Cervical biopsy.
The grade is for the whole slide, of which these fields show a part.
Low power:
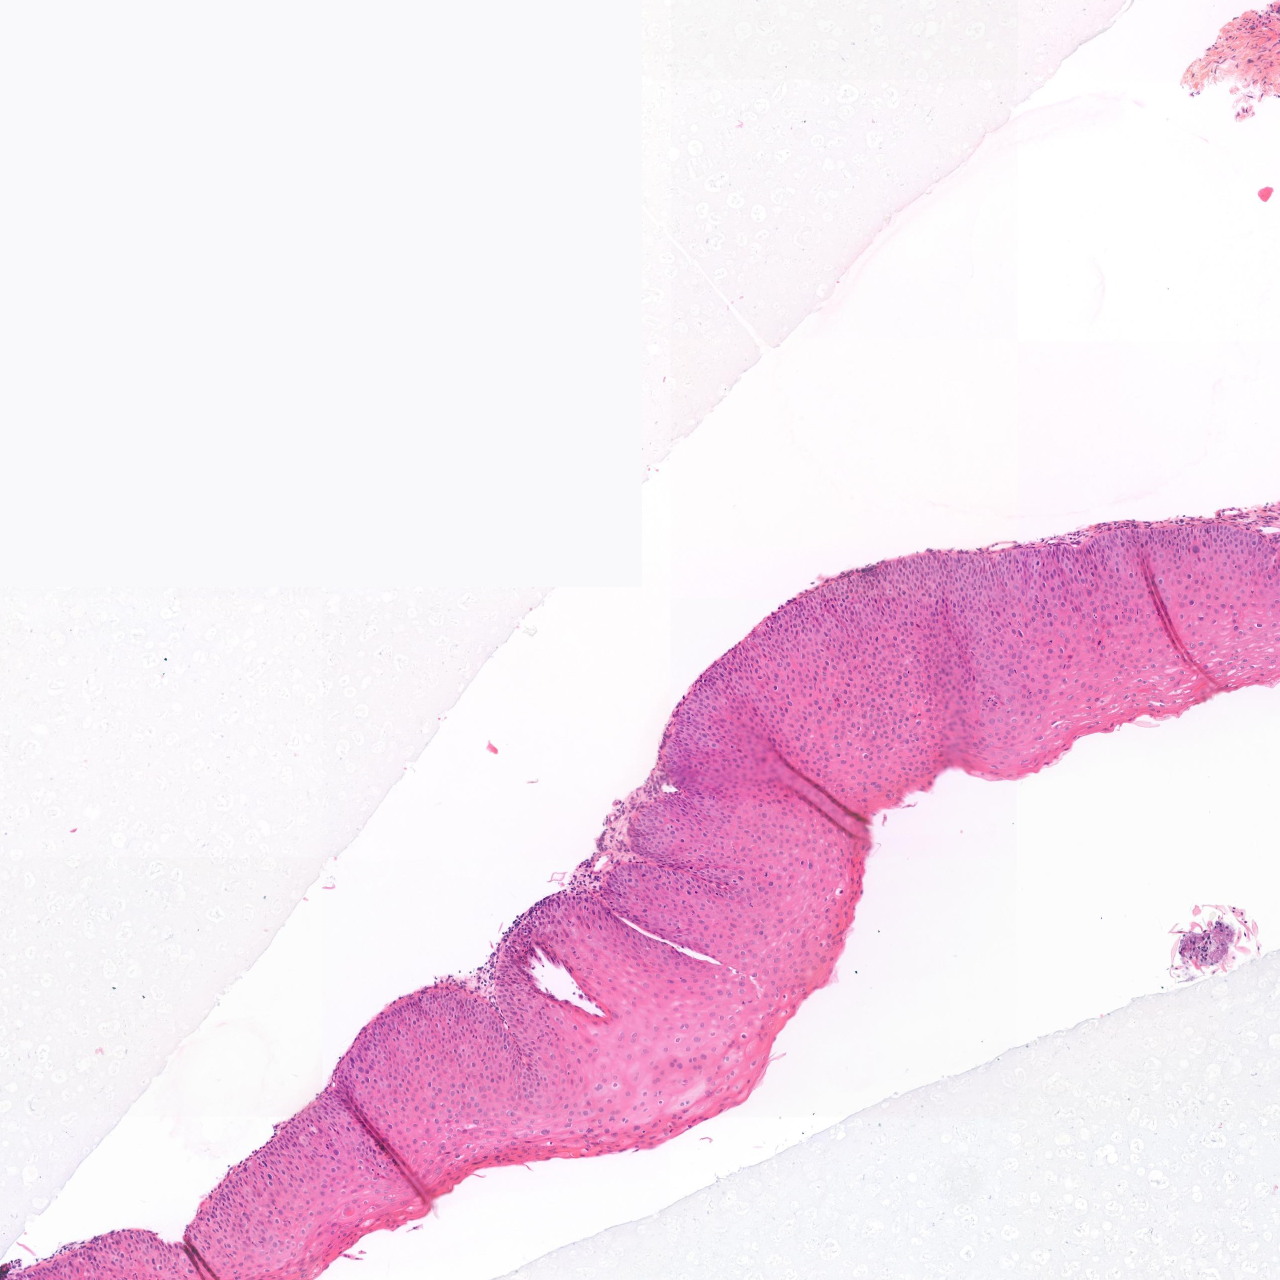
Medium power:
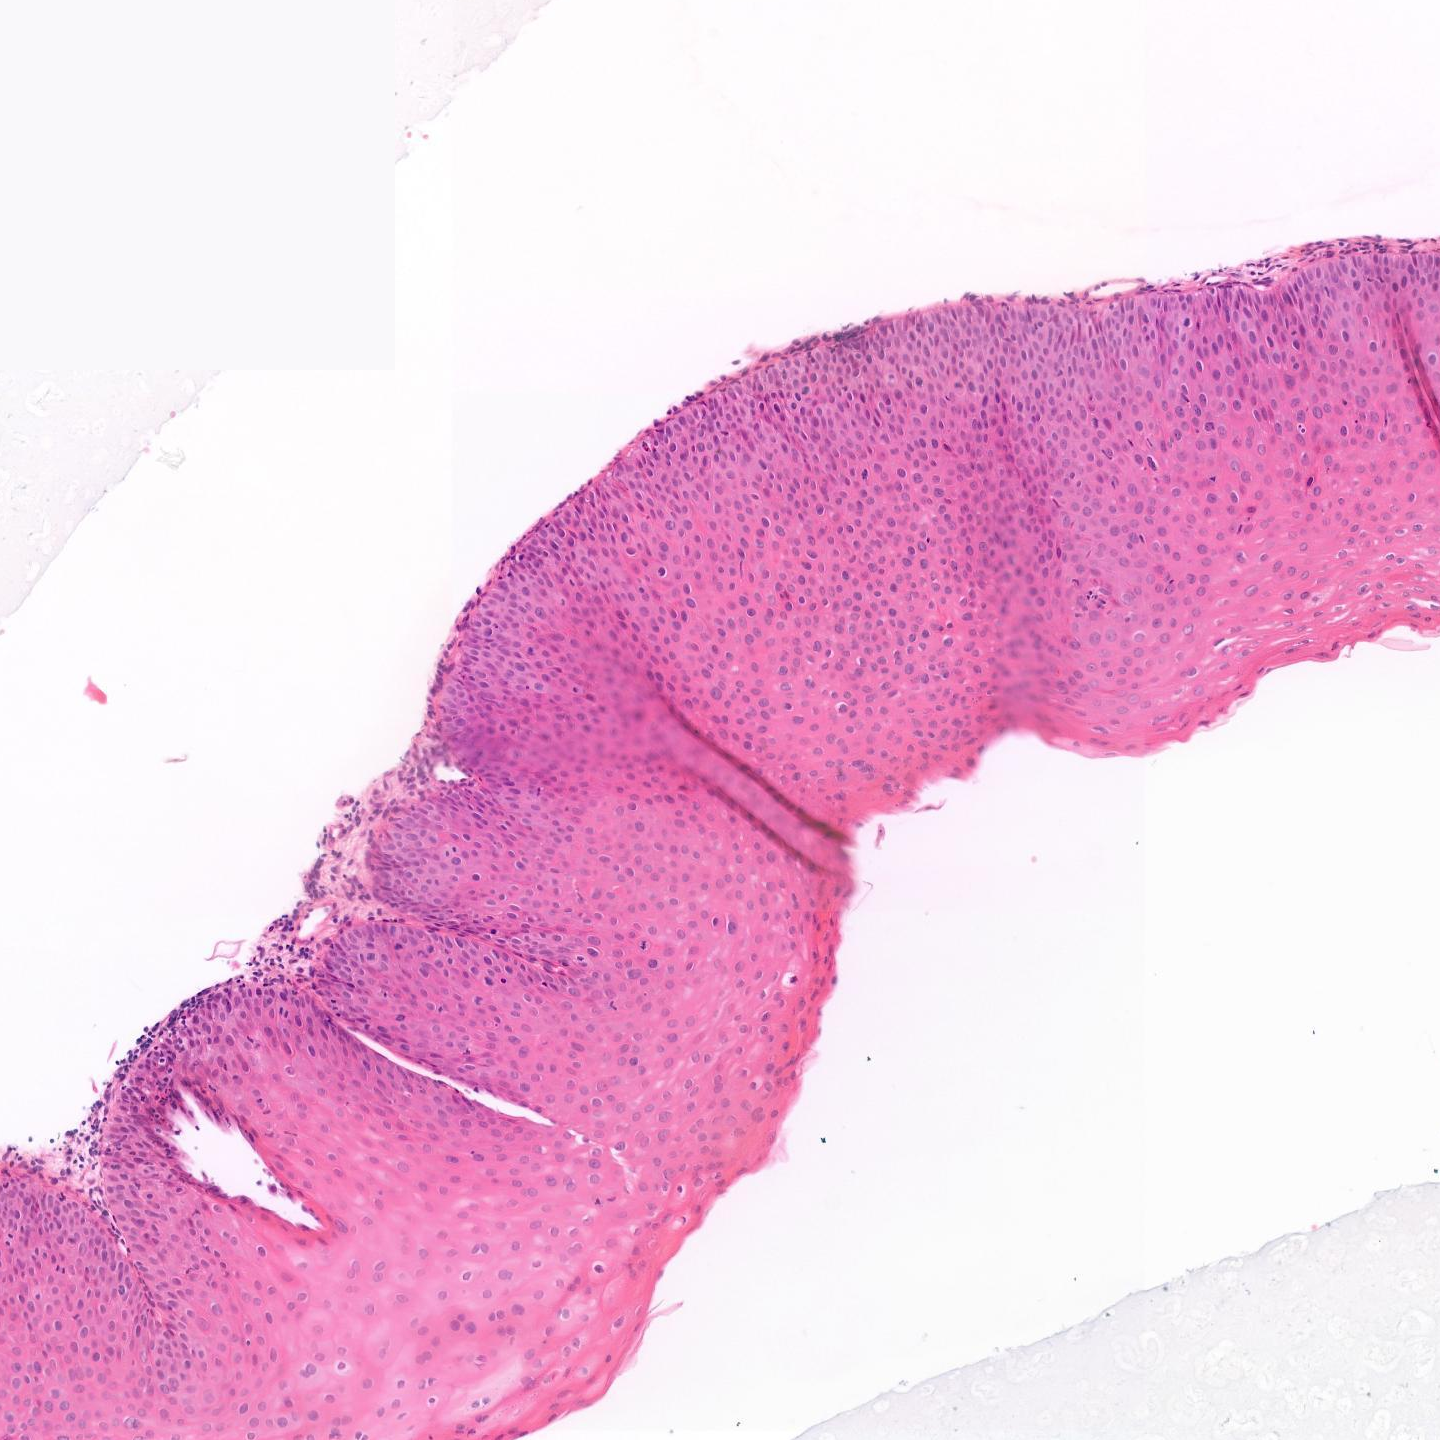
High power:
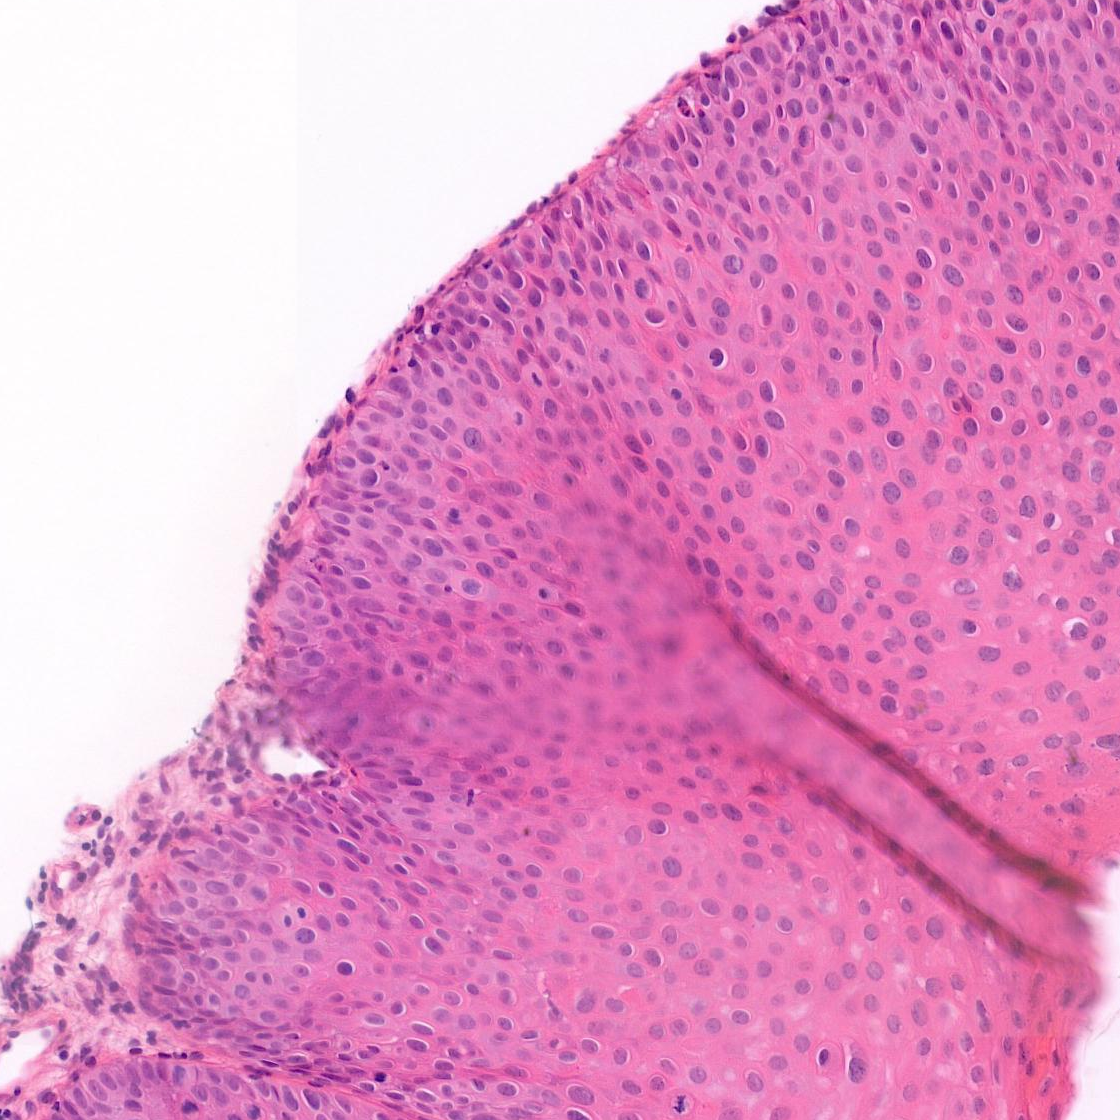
Most severe finding on the slide: HSIL (high-grade squamous intraepithelial lesion).